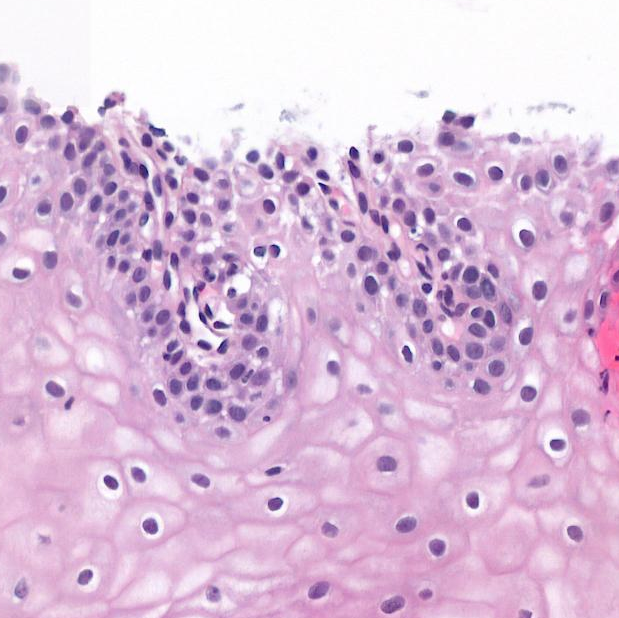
Biopsy of the uterine cervix.
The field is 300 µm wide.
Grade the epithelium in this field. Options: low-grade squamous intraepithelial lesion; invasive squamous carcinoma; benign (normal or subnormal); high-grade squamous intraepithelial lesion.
Benign (normal or subnormal).